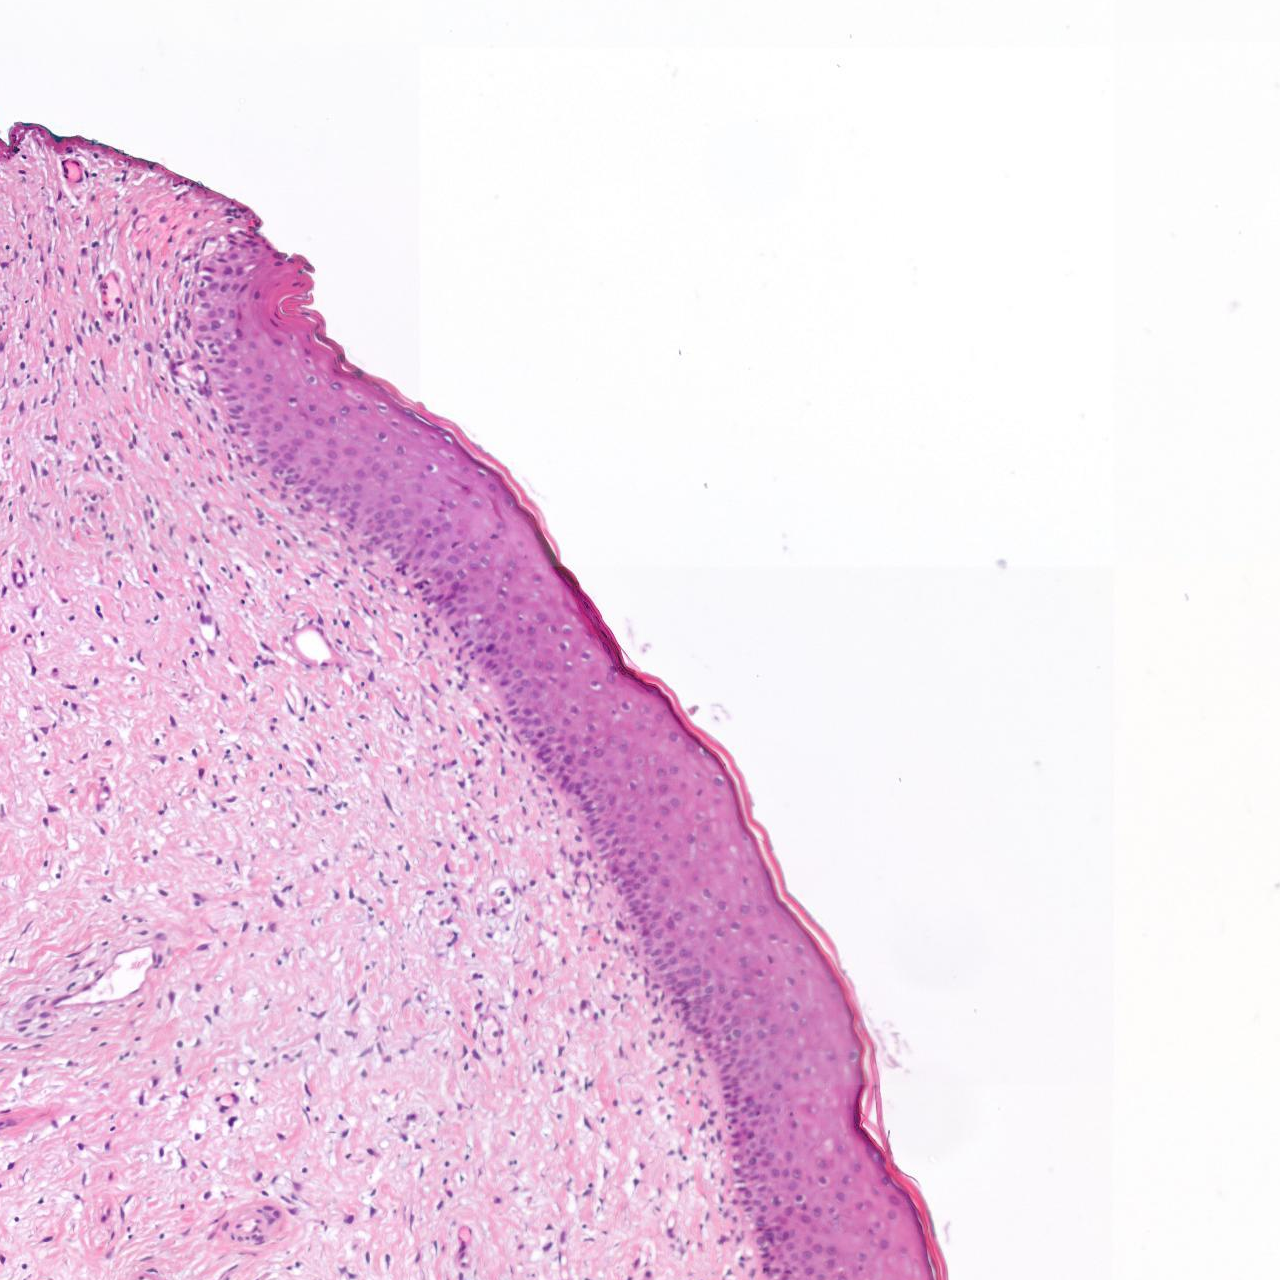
Cervical biopsy.
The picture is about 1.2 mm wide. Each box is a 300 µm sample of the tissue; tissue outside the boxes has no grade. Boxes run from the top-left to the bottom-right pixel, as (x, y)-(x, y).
Benign (normal or subnormal): (256, 359)-(565, 668); (585, 843)-(894, 1152)